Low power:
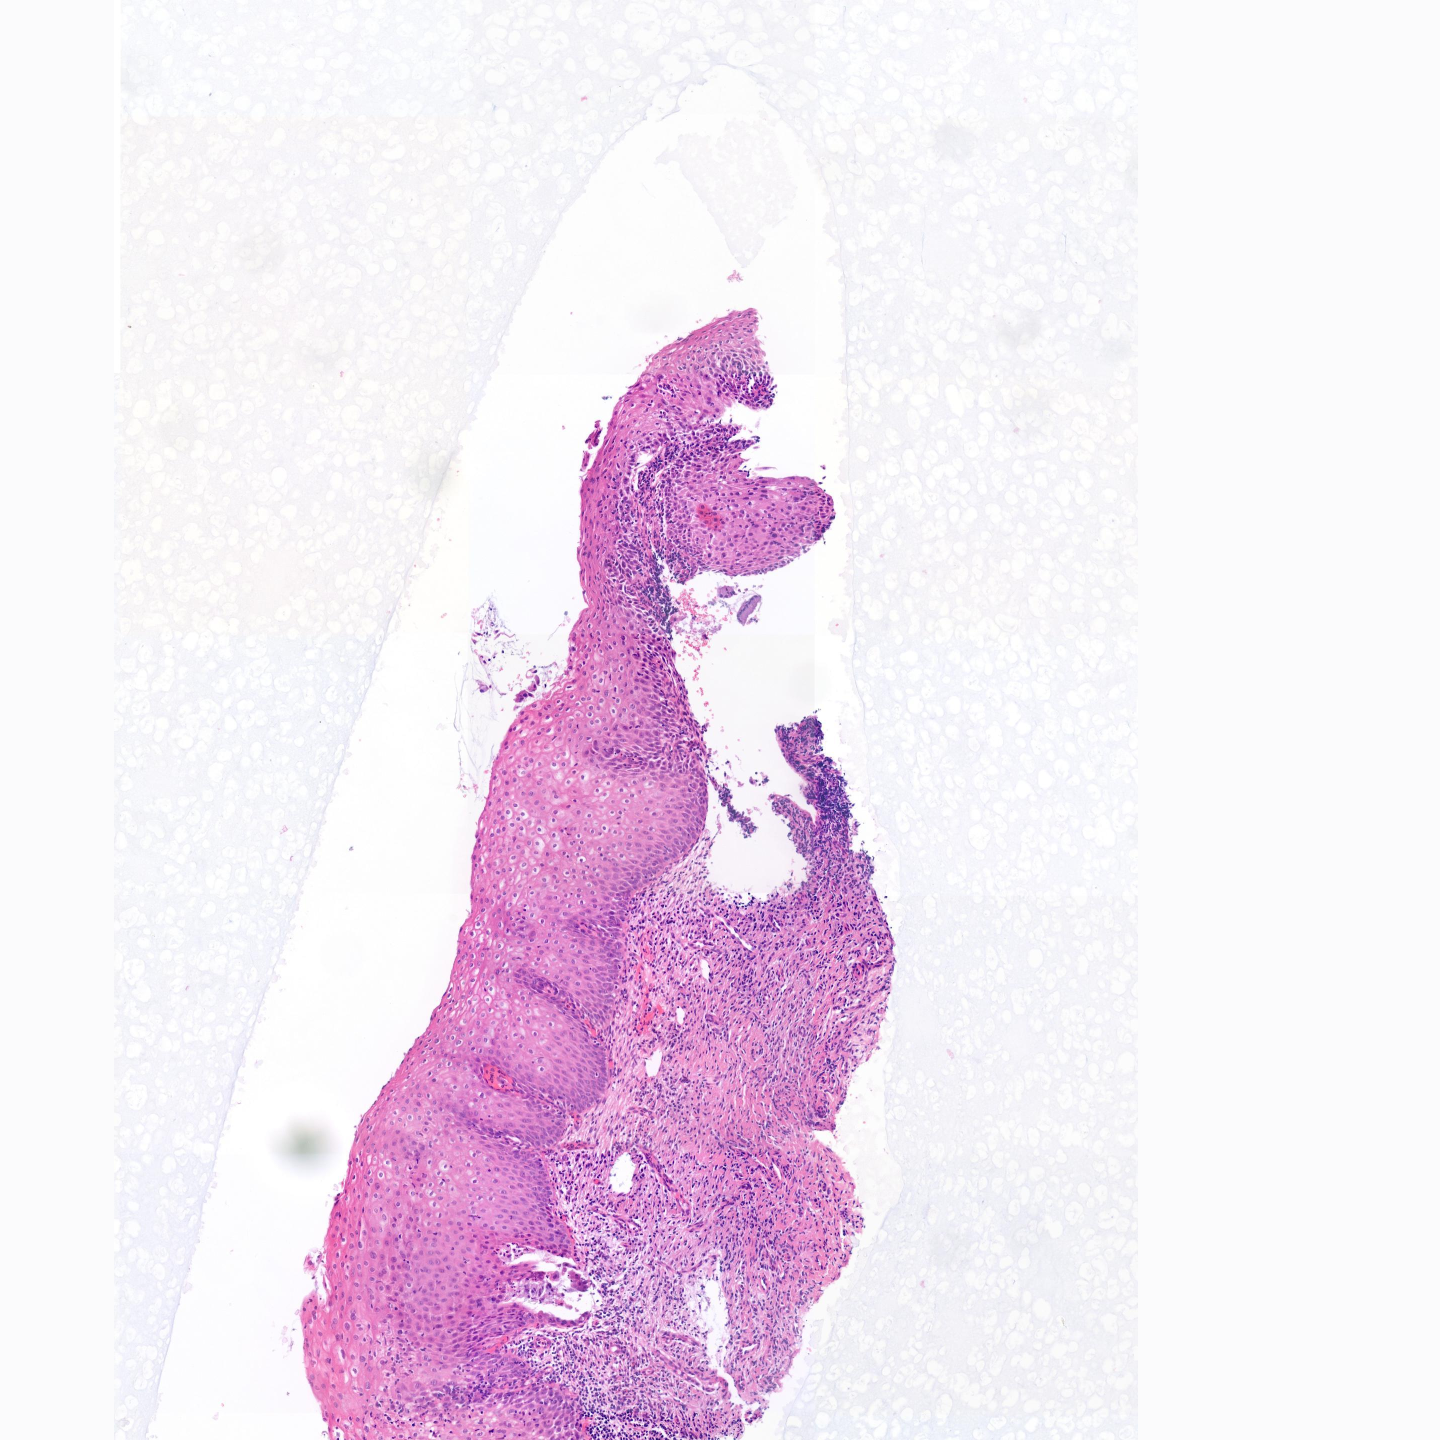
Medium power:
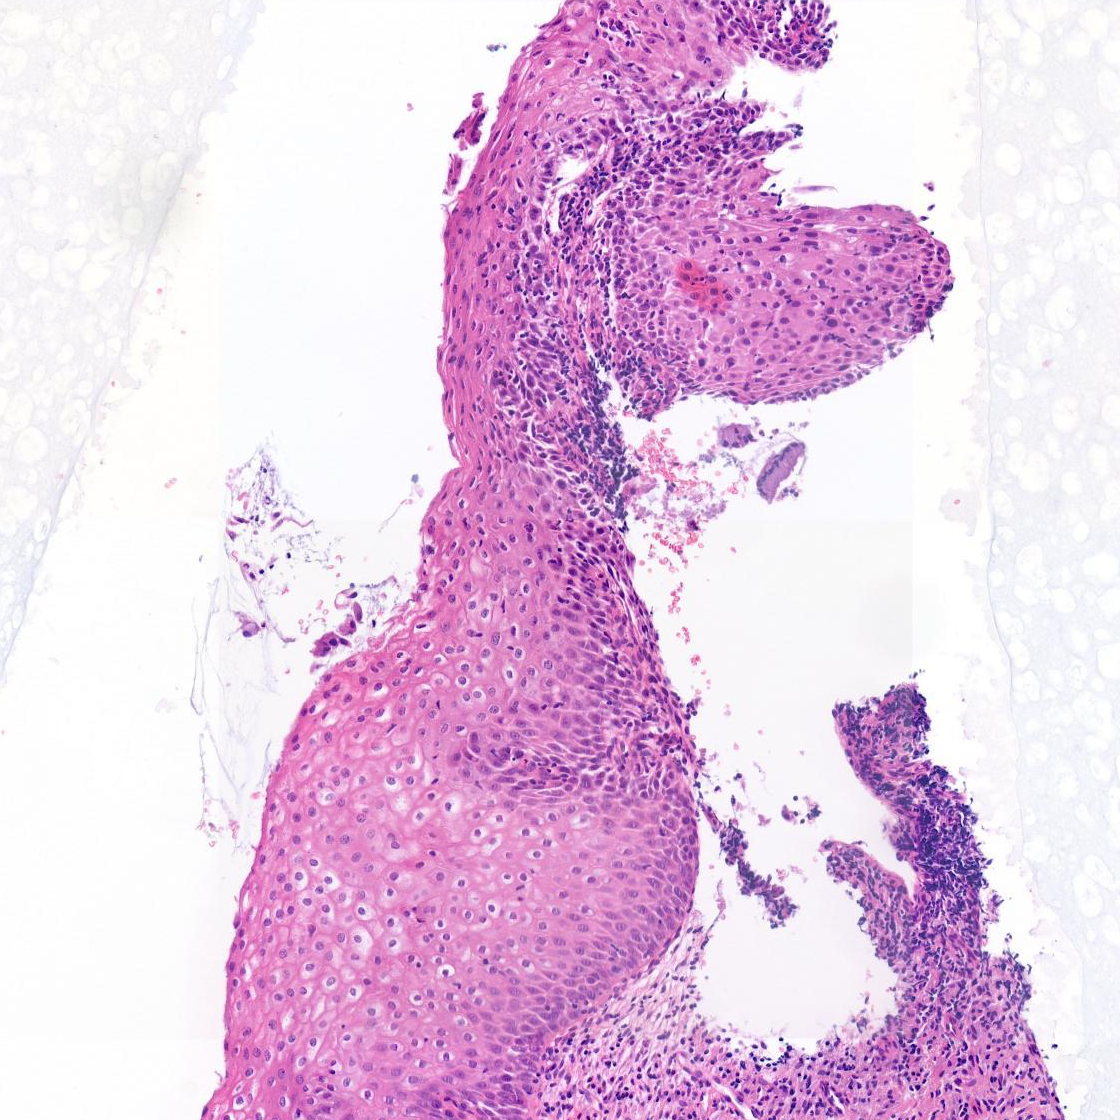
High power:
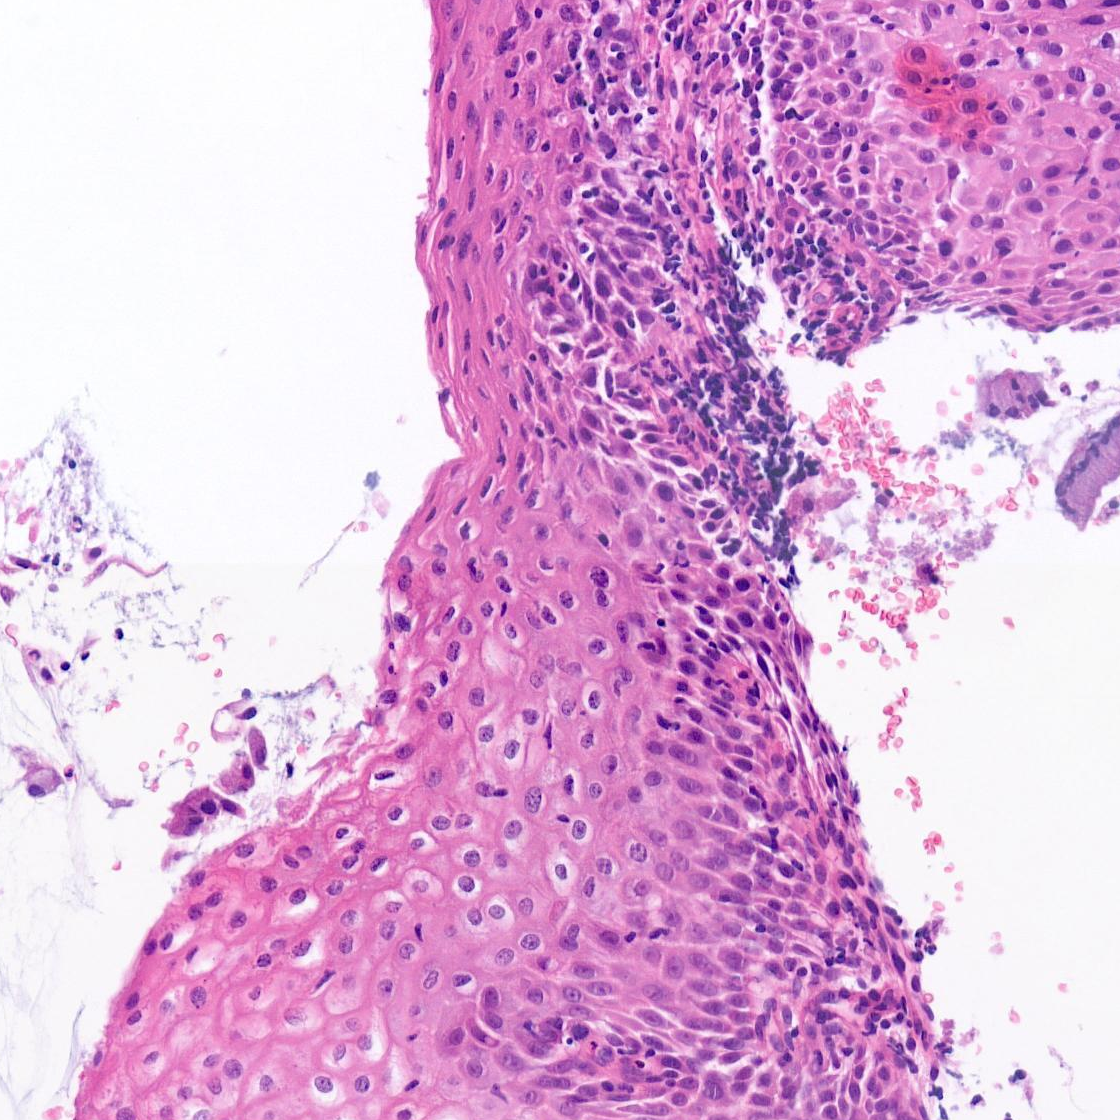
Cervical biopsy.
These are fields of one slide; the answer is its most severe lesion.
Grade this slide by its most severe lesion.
Most severe finding on the slide: benign (normal or subnormal).